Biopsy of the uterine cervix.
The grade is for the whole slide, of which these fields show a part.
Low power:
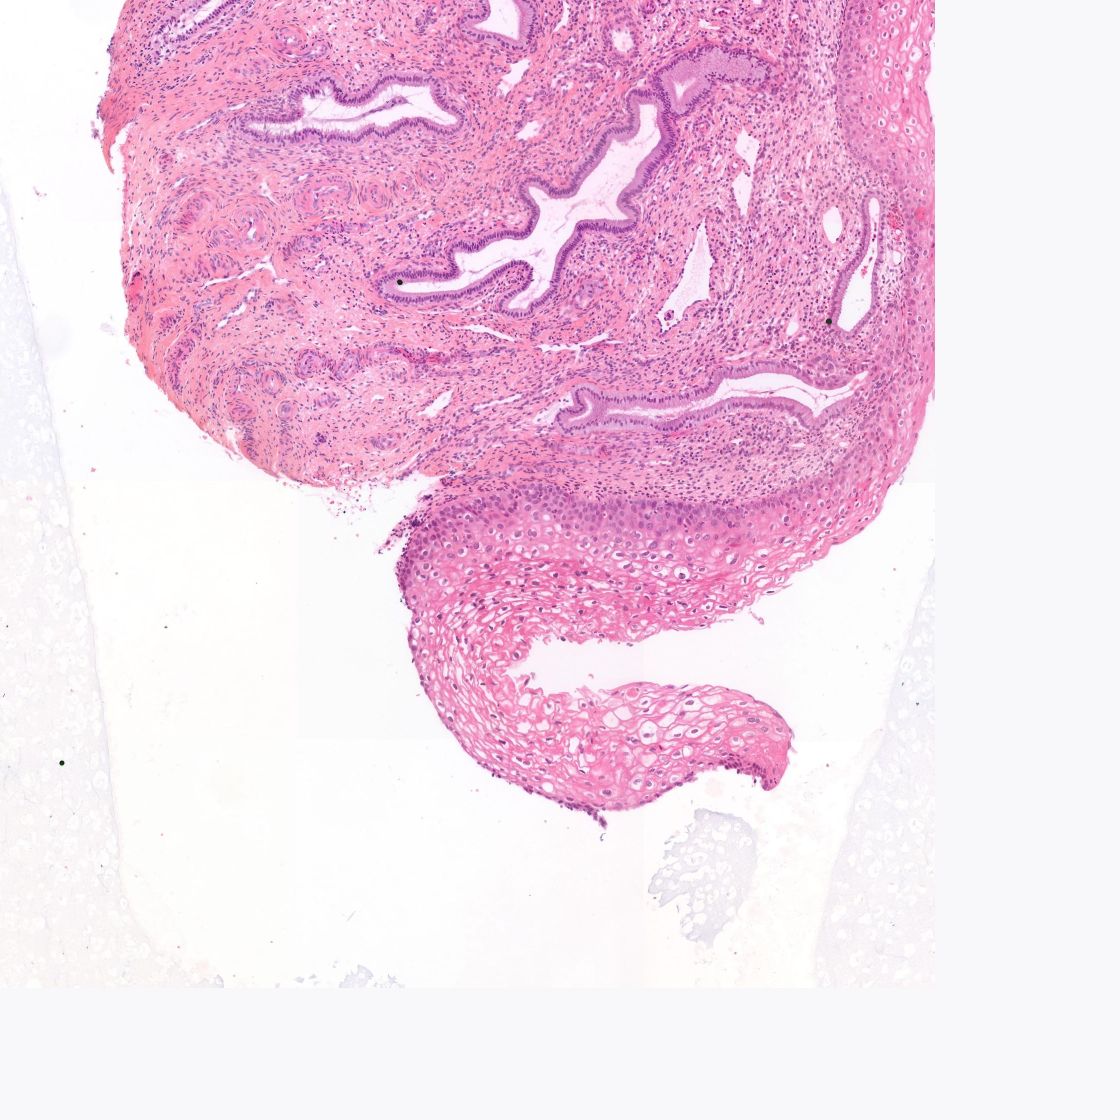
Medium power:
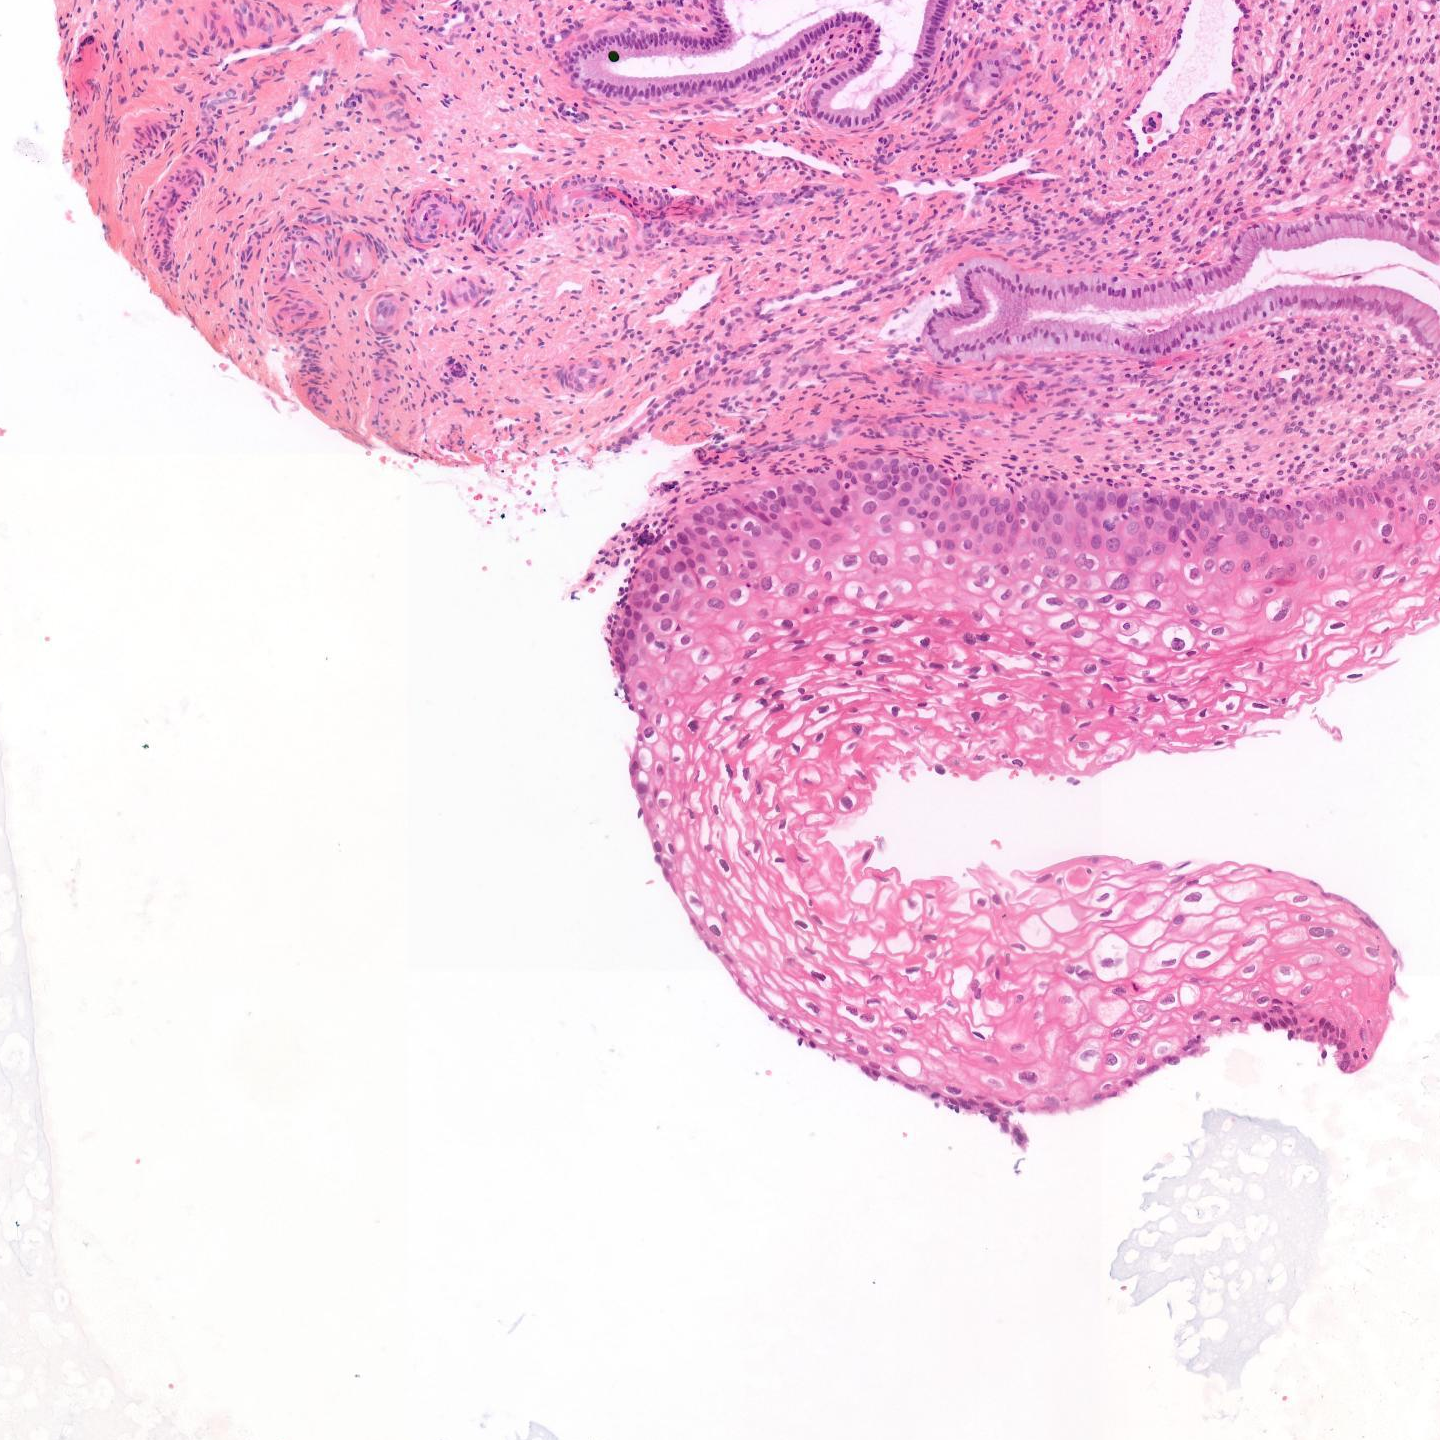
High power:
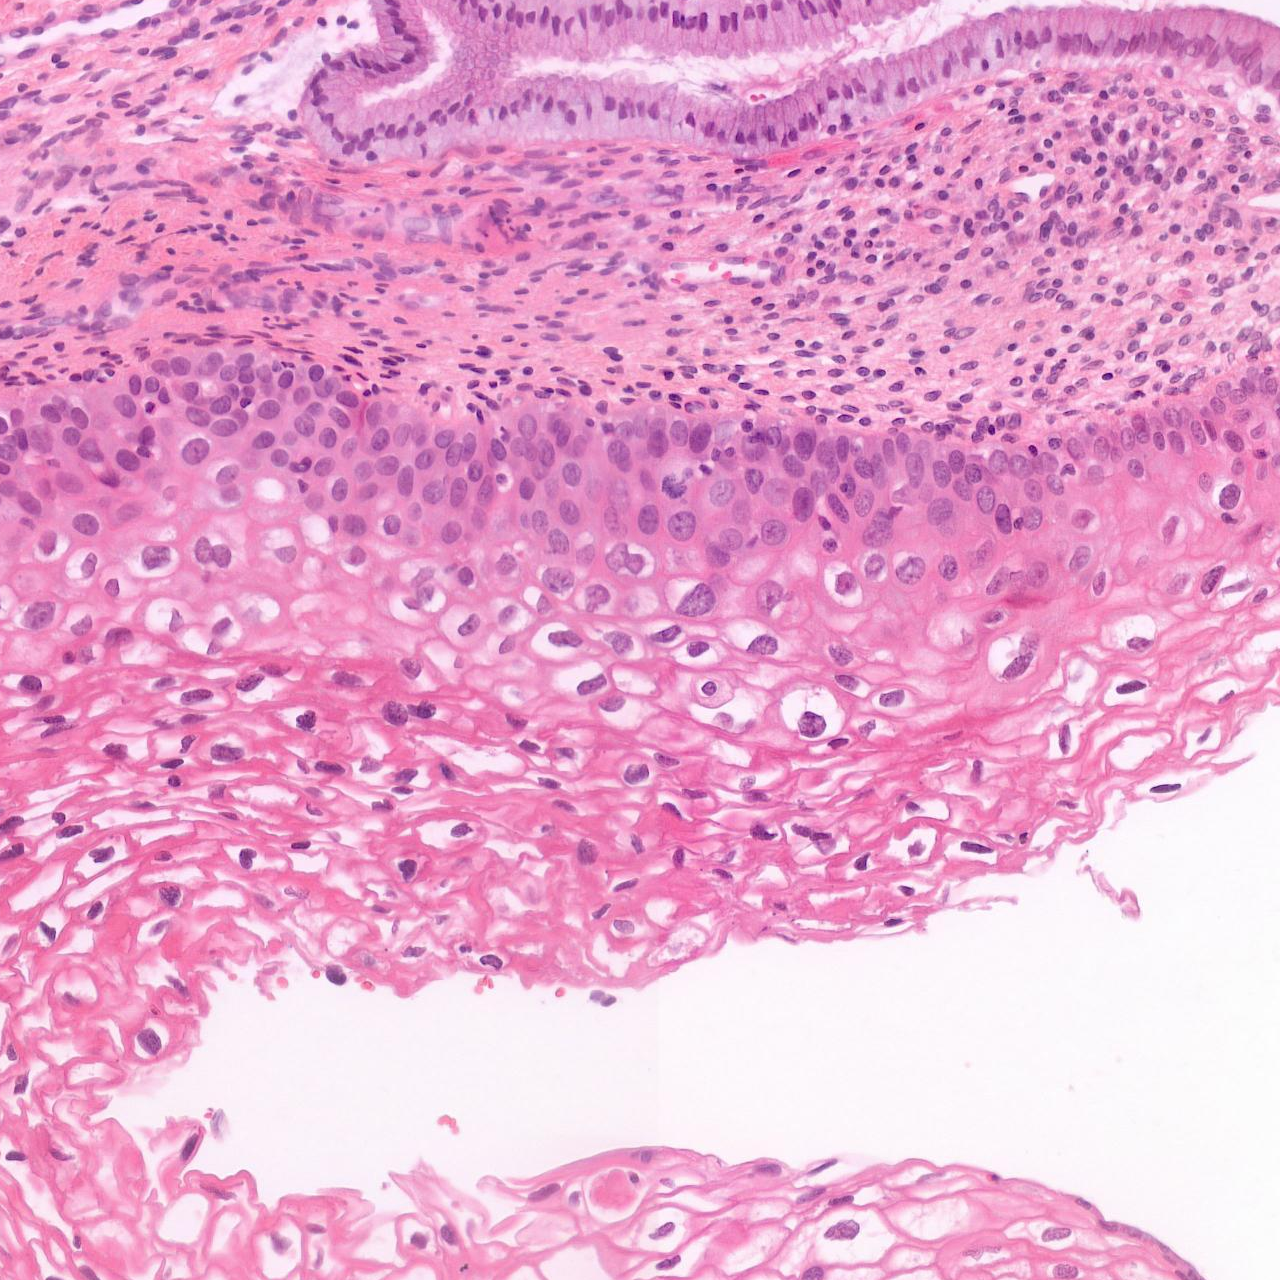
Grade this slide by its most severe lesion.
Most severe finding on the slide: LSIL (low-grade squamous intraepithelial lesion).